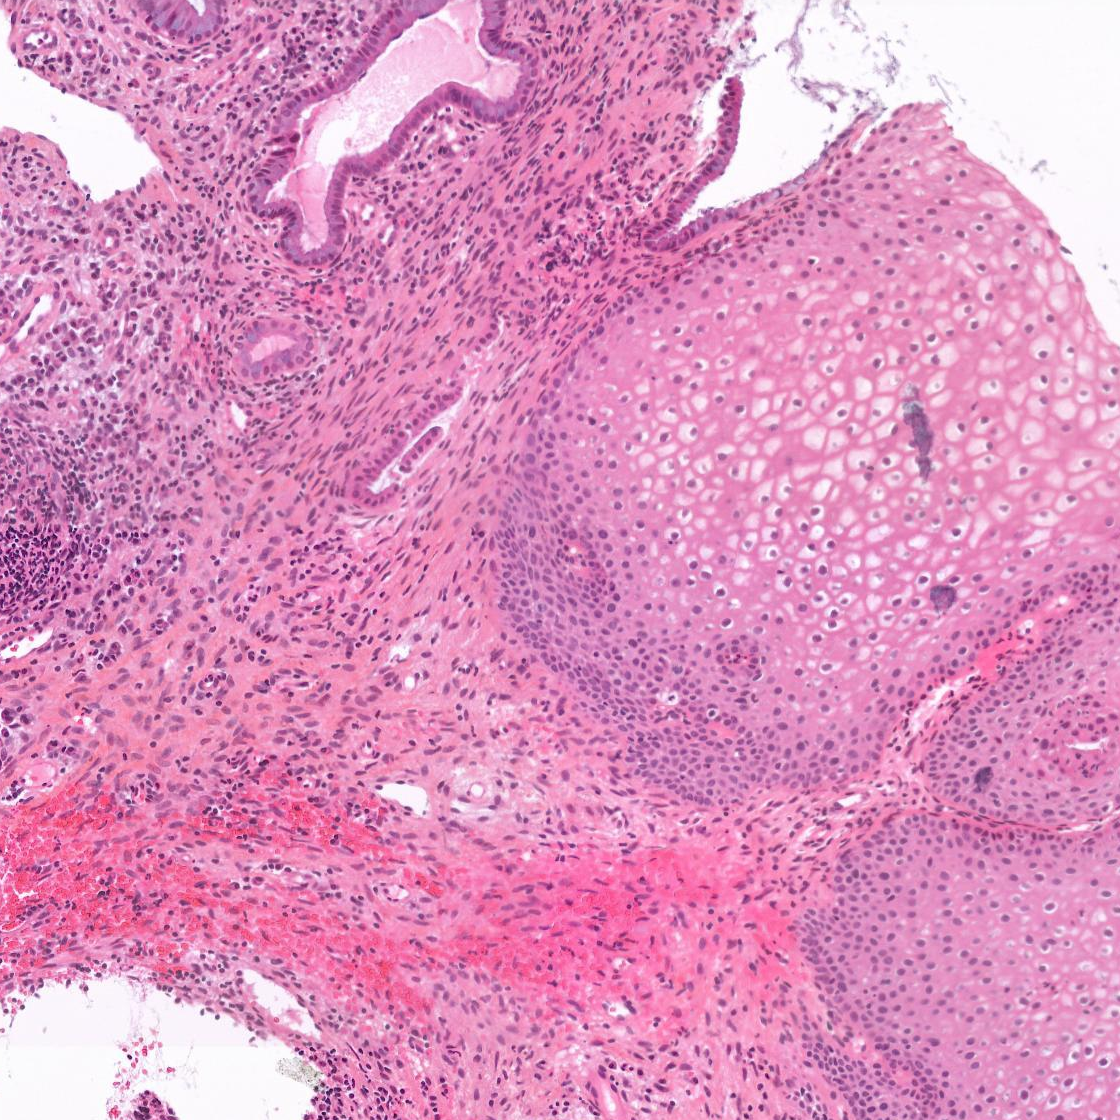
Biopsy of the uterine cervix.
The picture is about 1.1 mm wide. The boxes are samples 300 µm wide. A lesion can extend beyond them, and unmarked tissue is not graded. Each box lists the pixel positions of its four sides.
Benign: left=493, top=480, right=802, bottom=789